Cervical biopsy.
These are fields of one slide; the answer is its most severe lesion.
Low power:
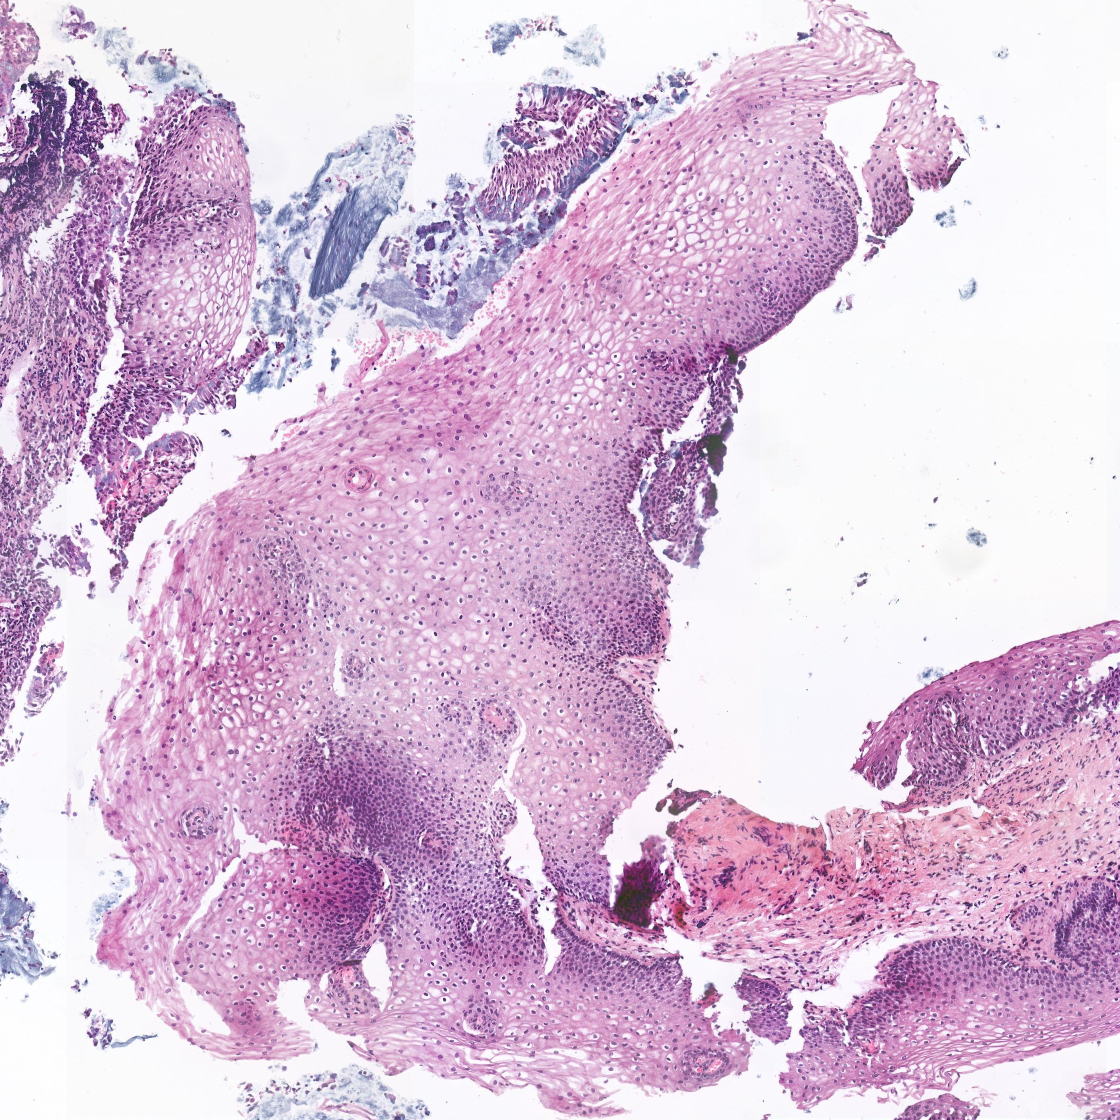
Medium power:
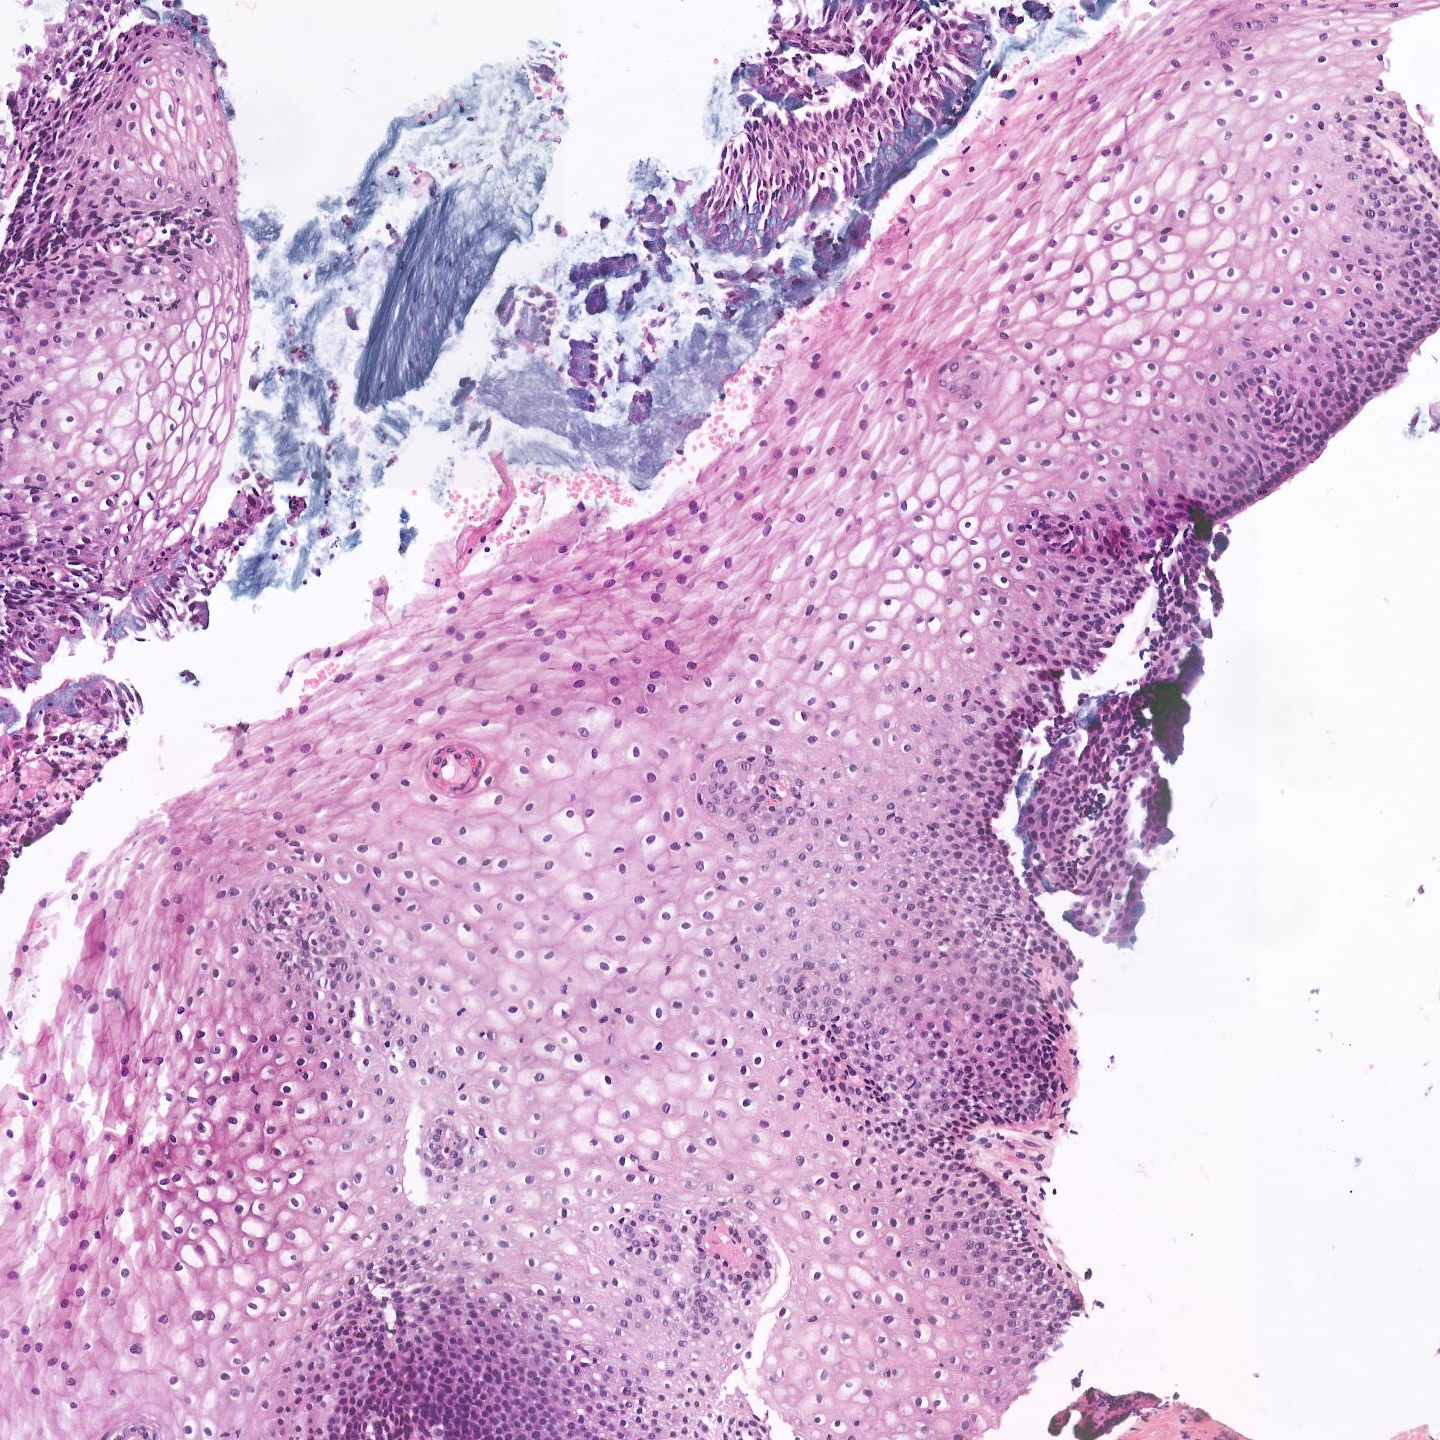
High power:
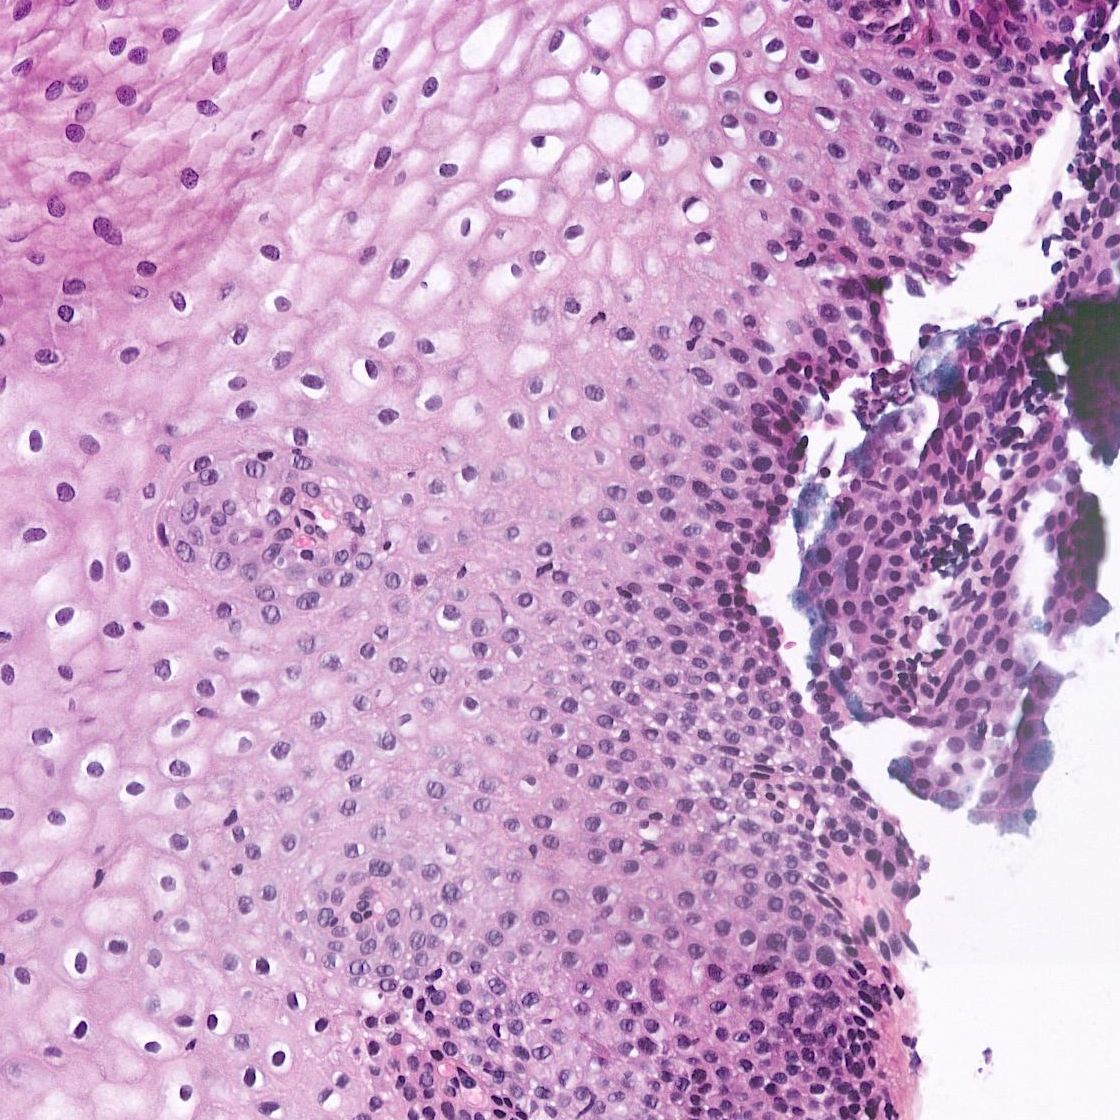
Slide grade: benign (normal or subnormal).